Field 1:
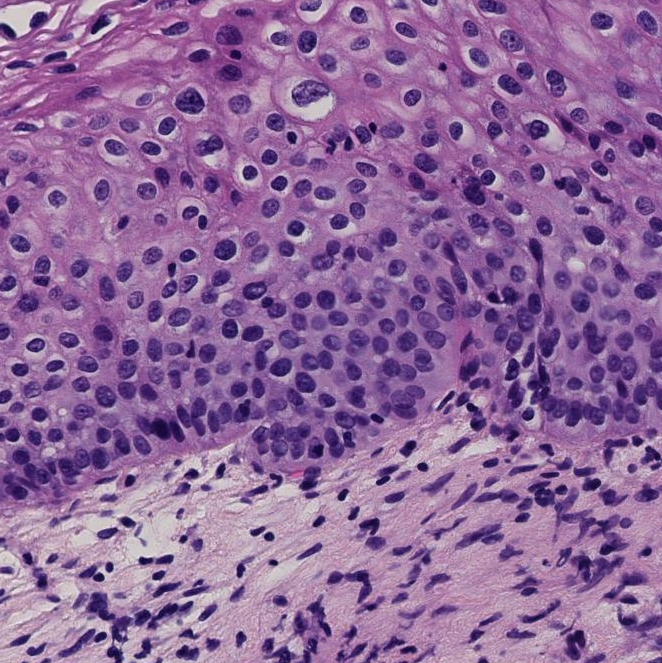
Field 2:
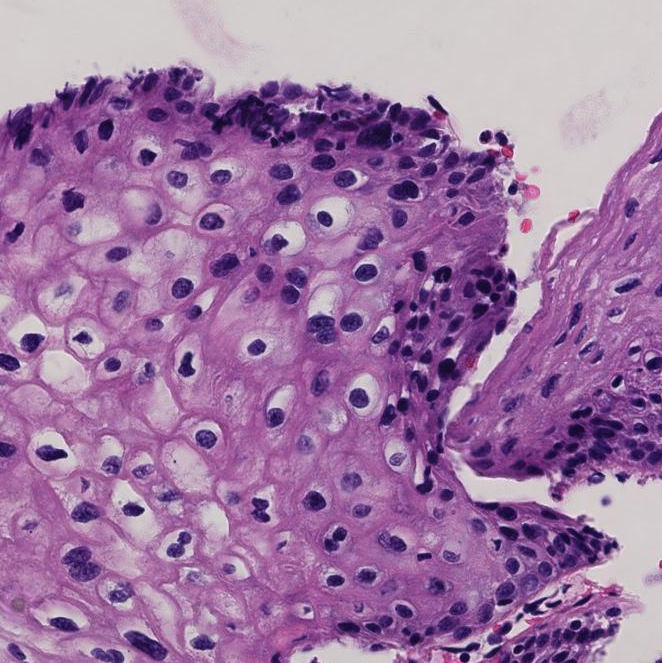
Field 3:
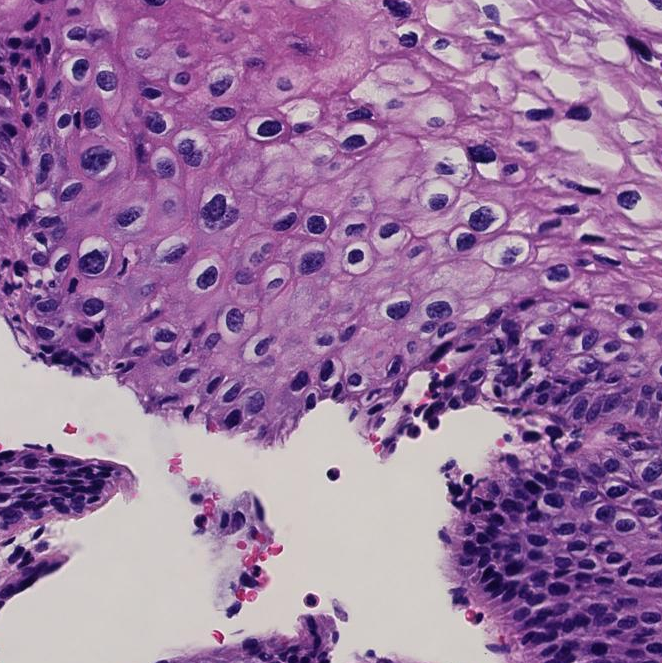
Cervical biopsy.
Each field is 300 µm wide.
Field 1: LSIL (low-grade squamous intraepithelial lesion).
Field 2: LSIL (low-grade squamous intraepithelial lesion).
Field 3: LSIL (low-grade squamous intraepithelial lesion).